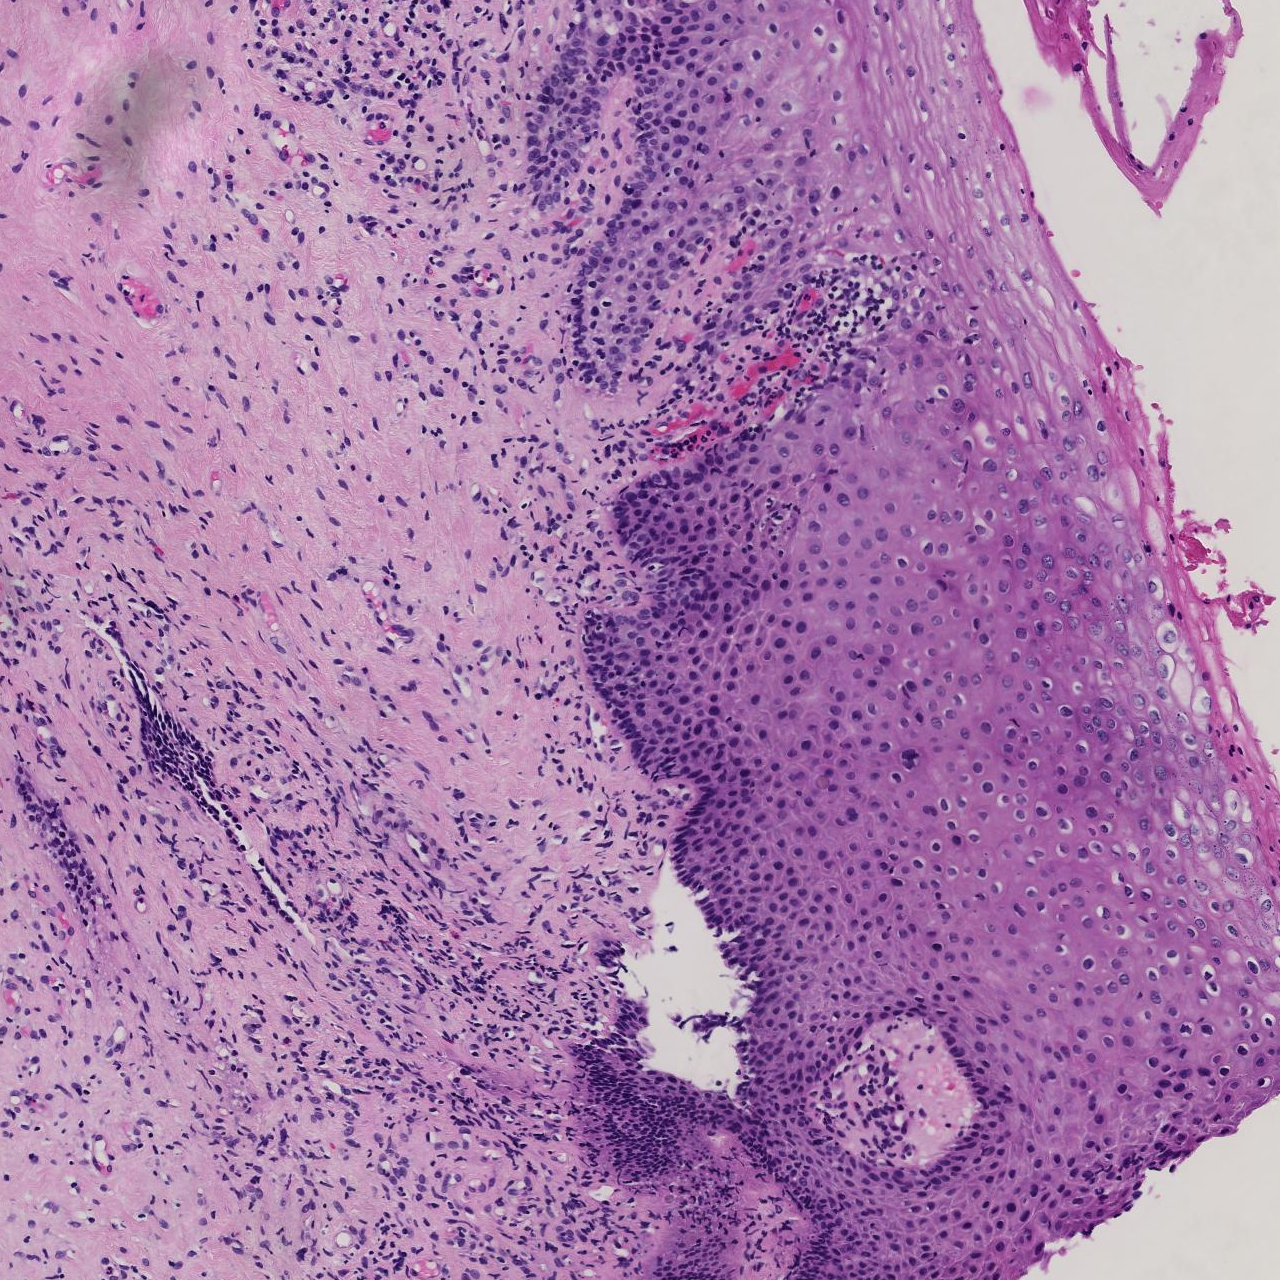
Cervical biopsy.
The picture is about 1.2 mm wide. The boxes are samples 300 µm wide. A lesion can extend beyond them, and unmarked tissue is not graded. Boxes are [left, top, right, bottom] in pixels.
Benign: [532, 657, 864, 988]